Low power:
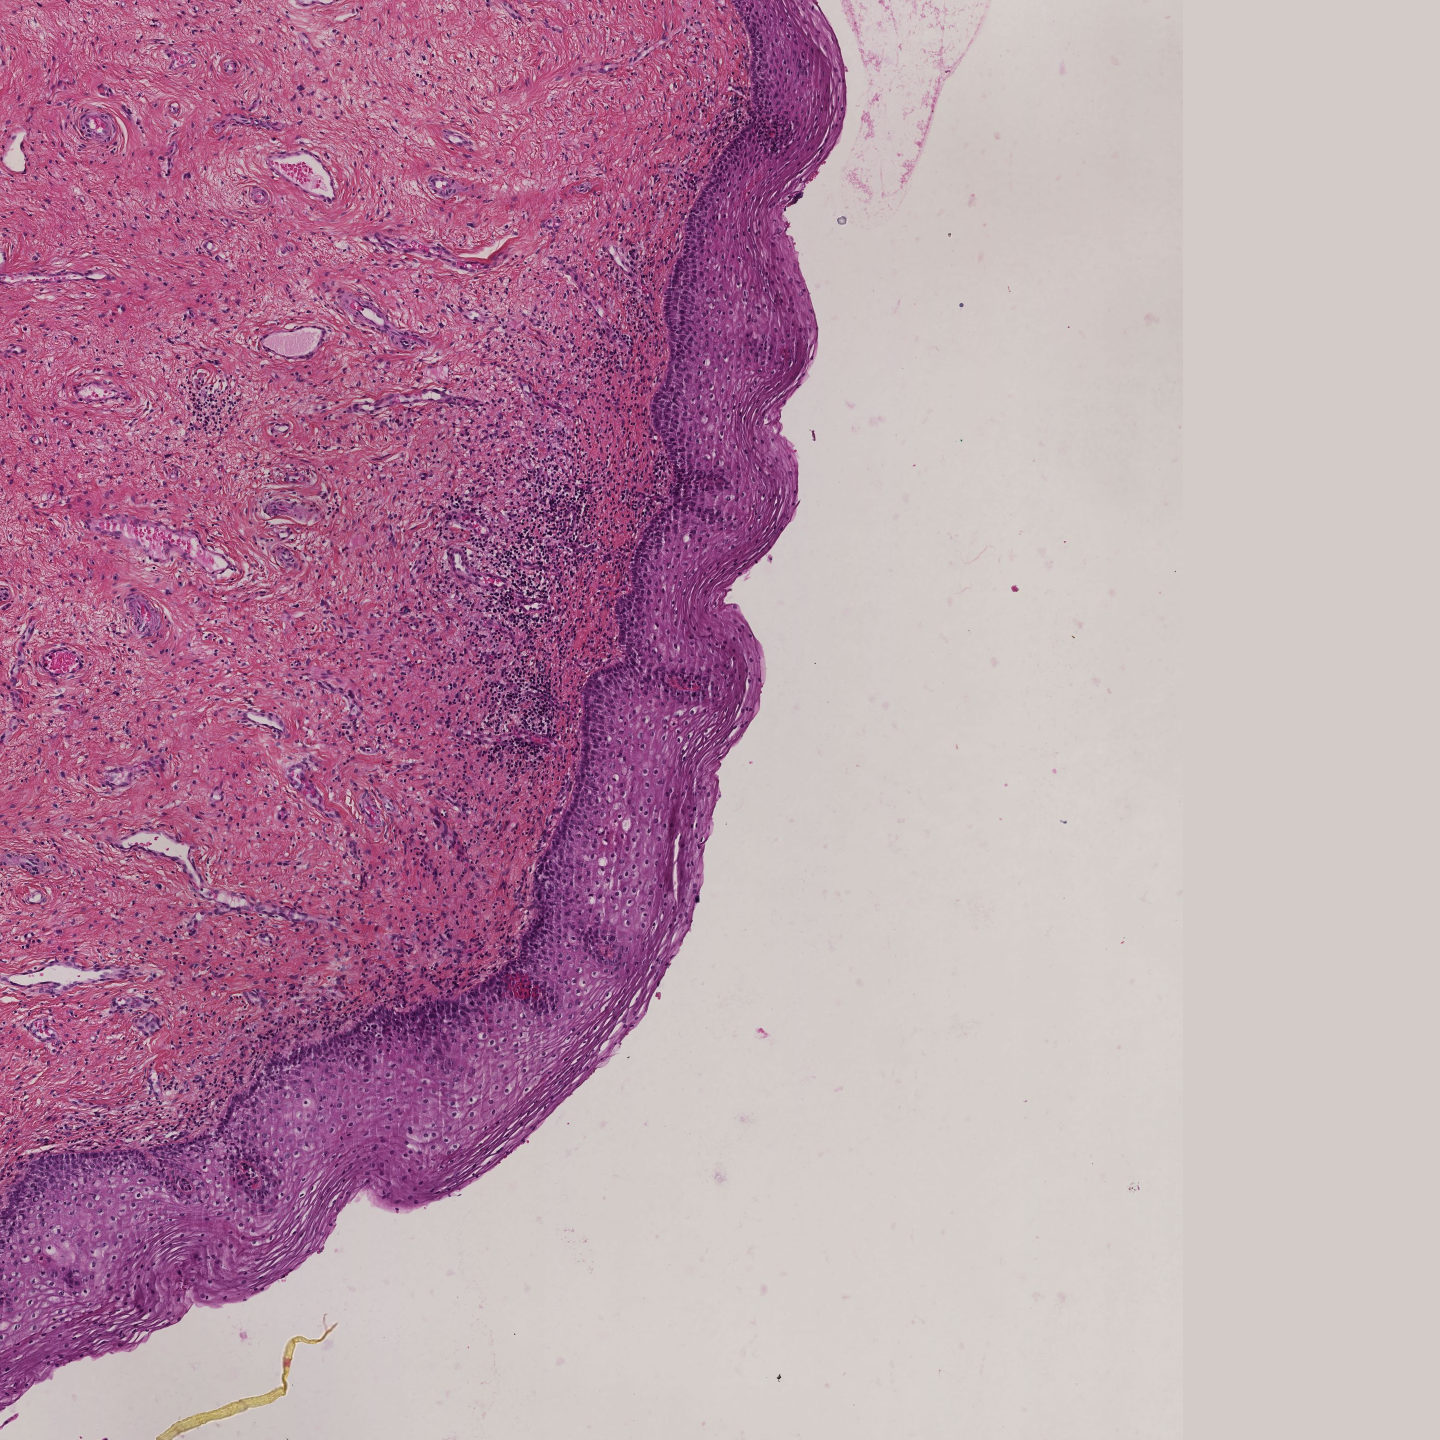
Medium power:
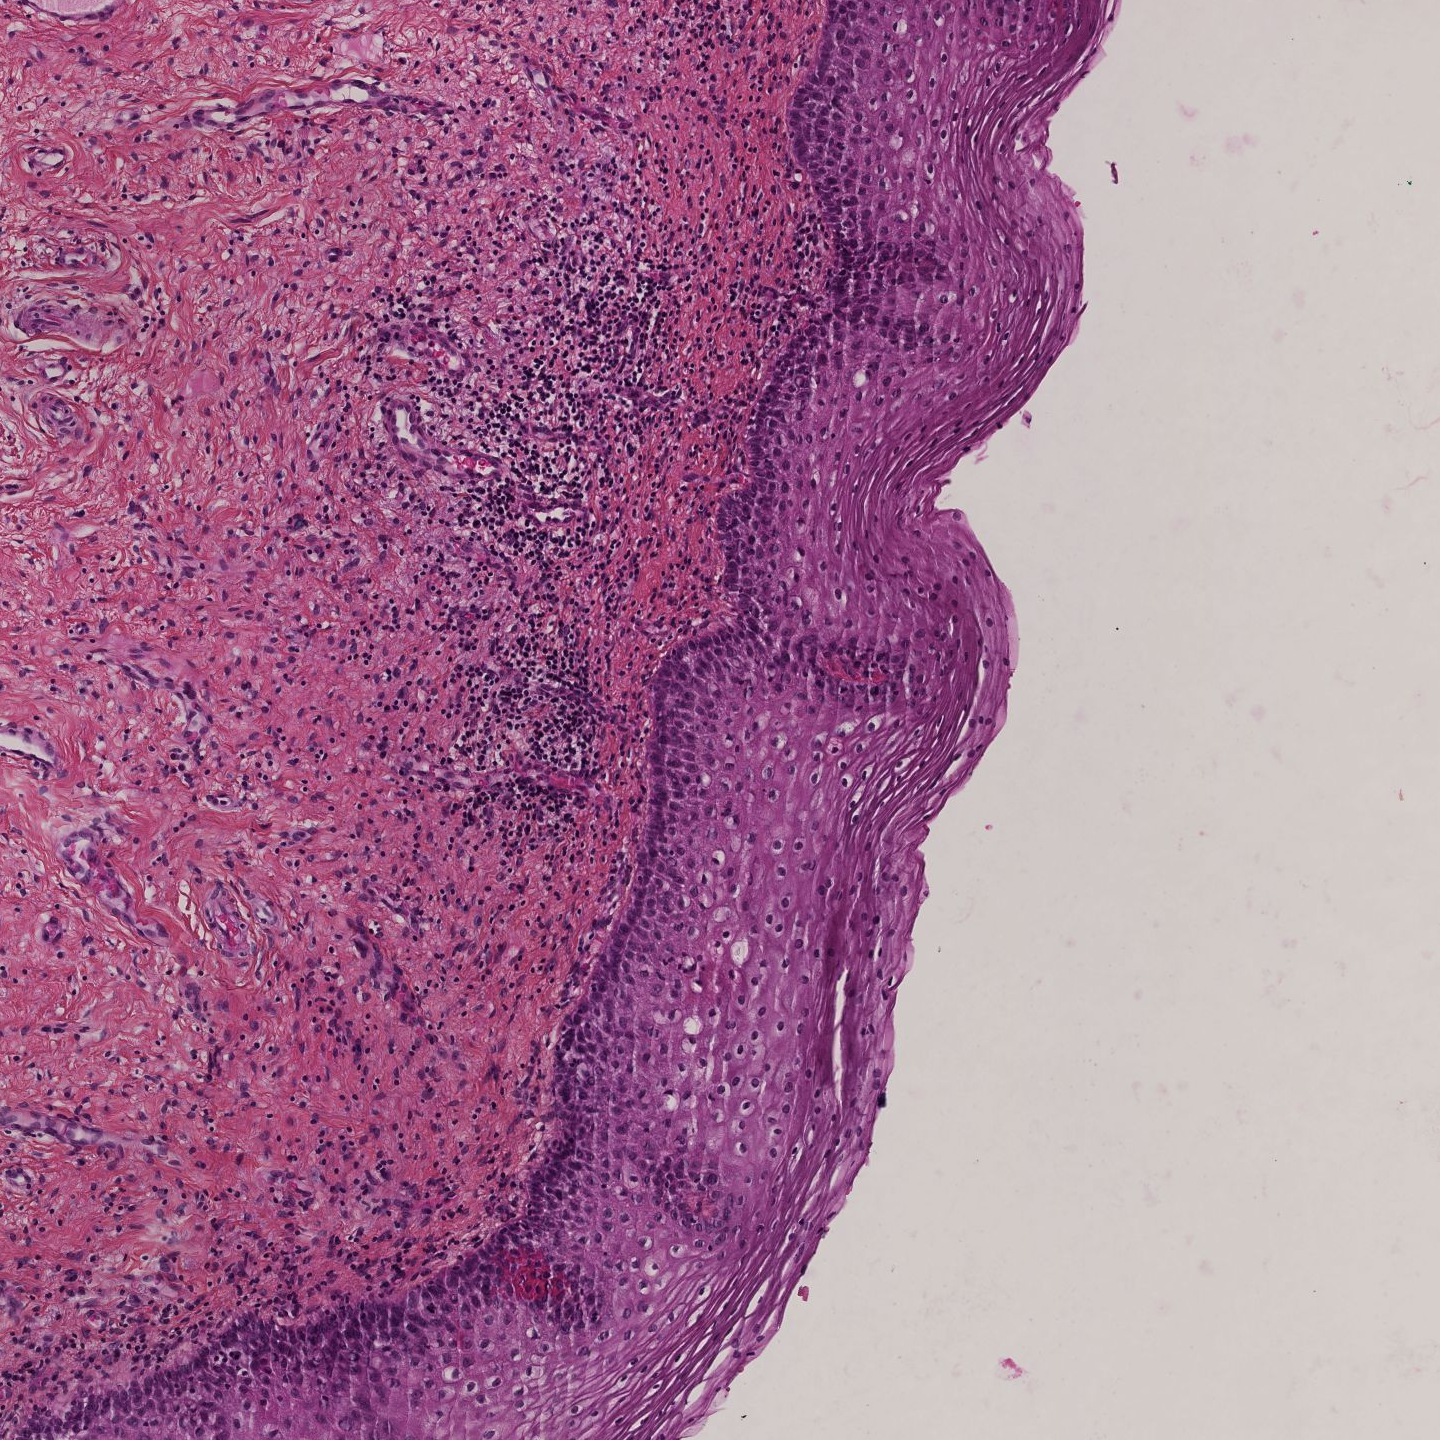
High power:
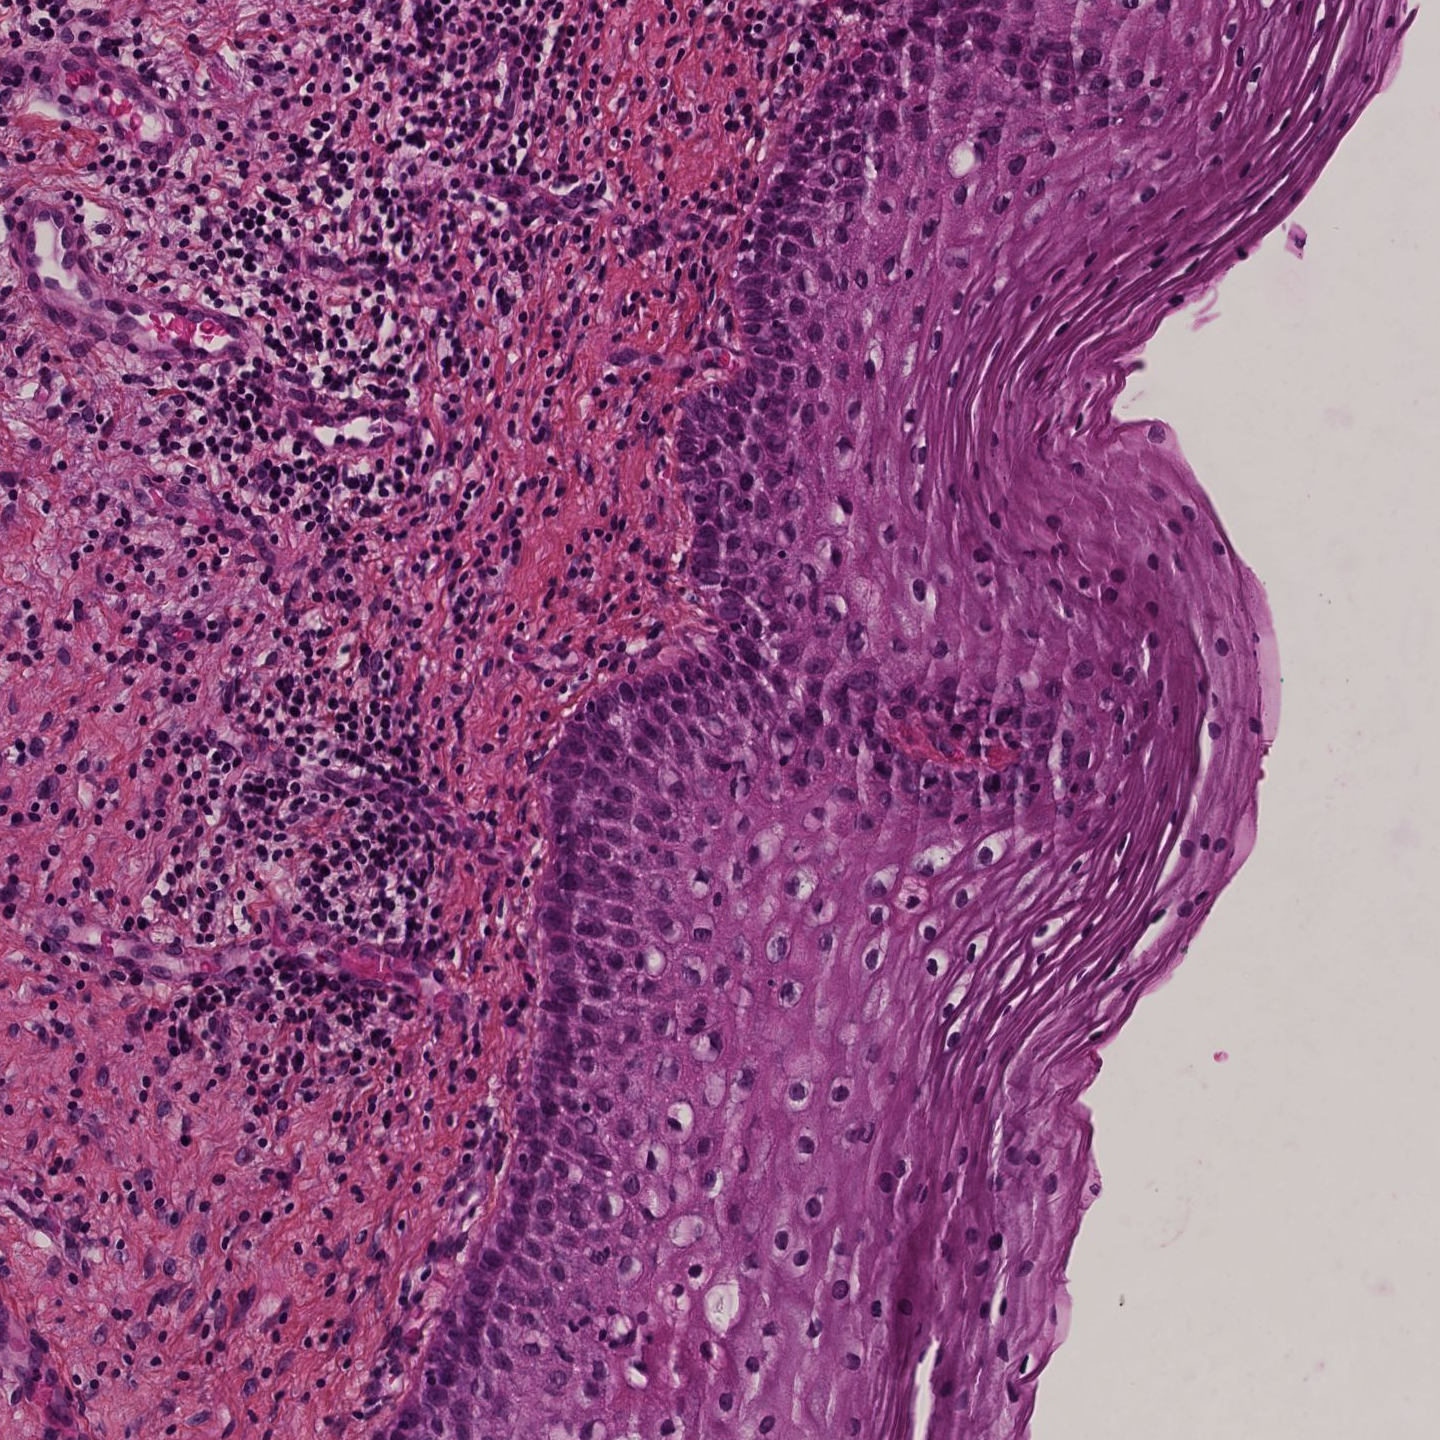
Cone excision of the uterine cervix.
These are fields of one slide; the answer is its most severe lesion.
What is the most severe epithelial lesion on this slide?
Benign.